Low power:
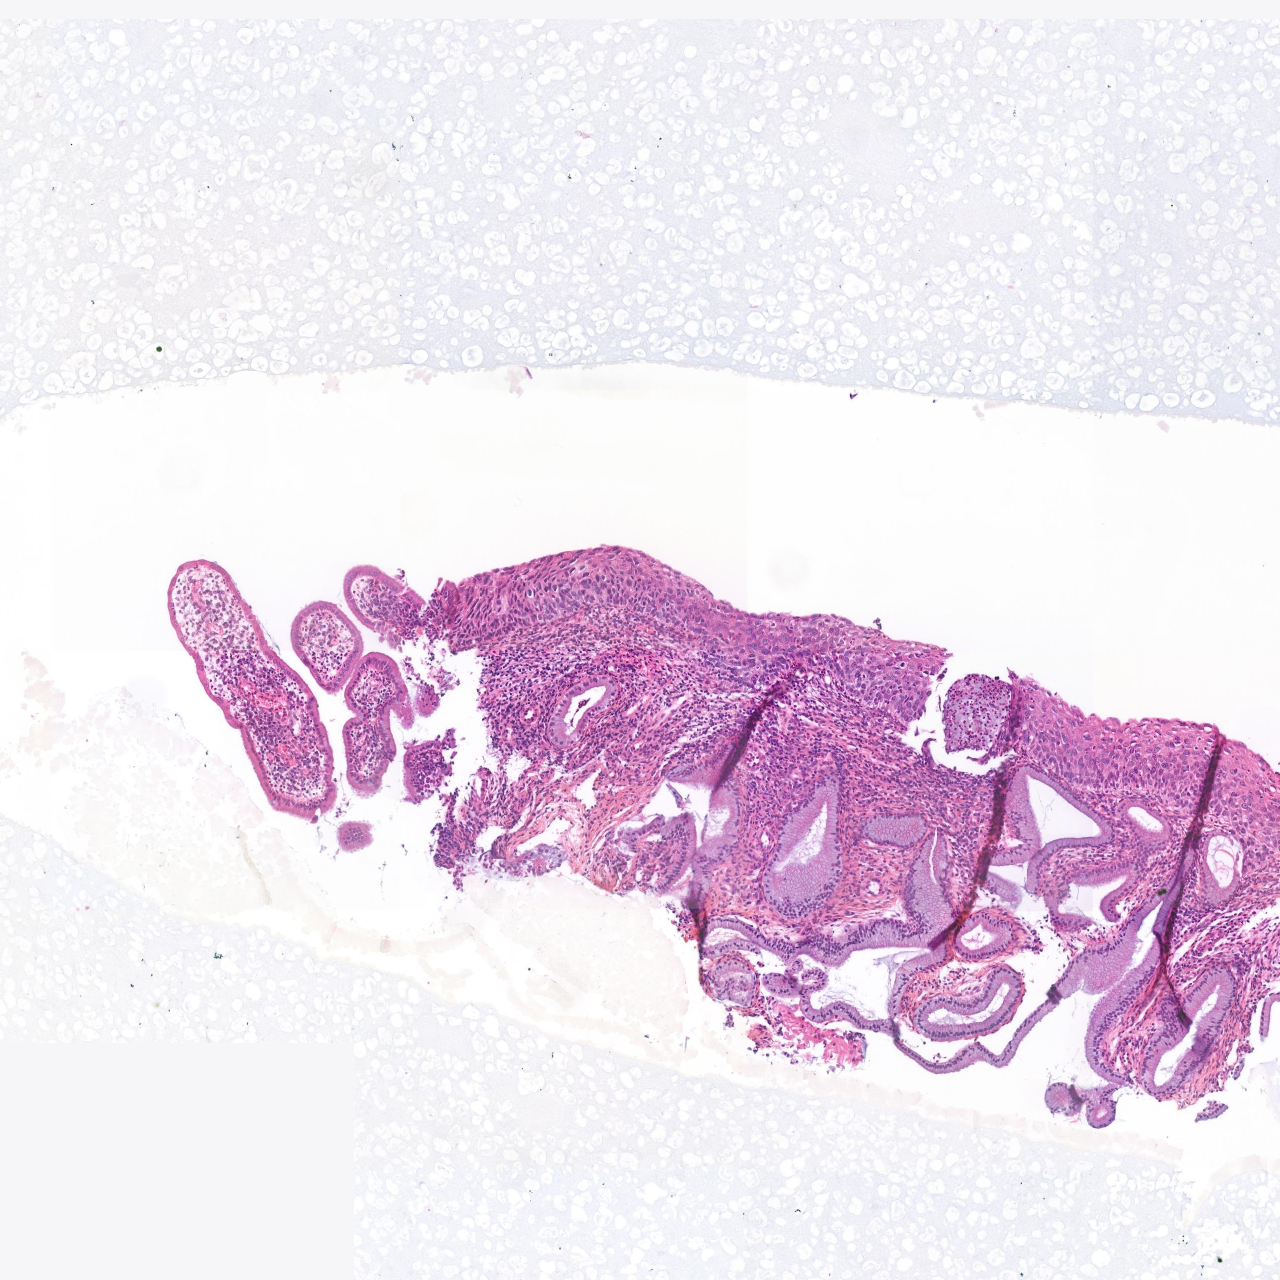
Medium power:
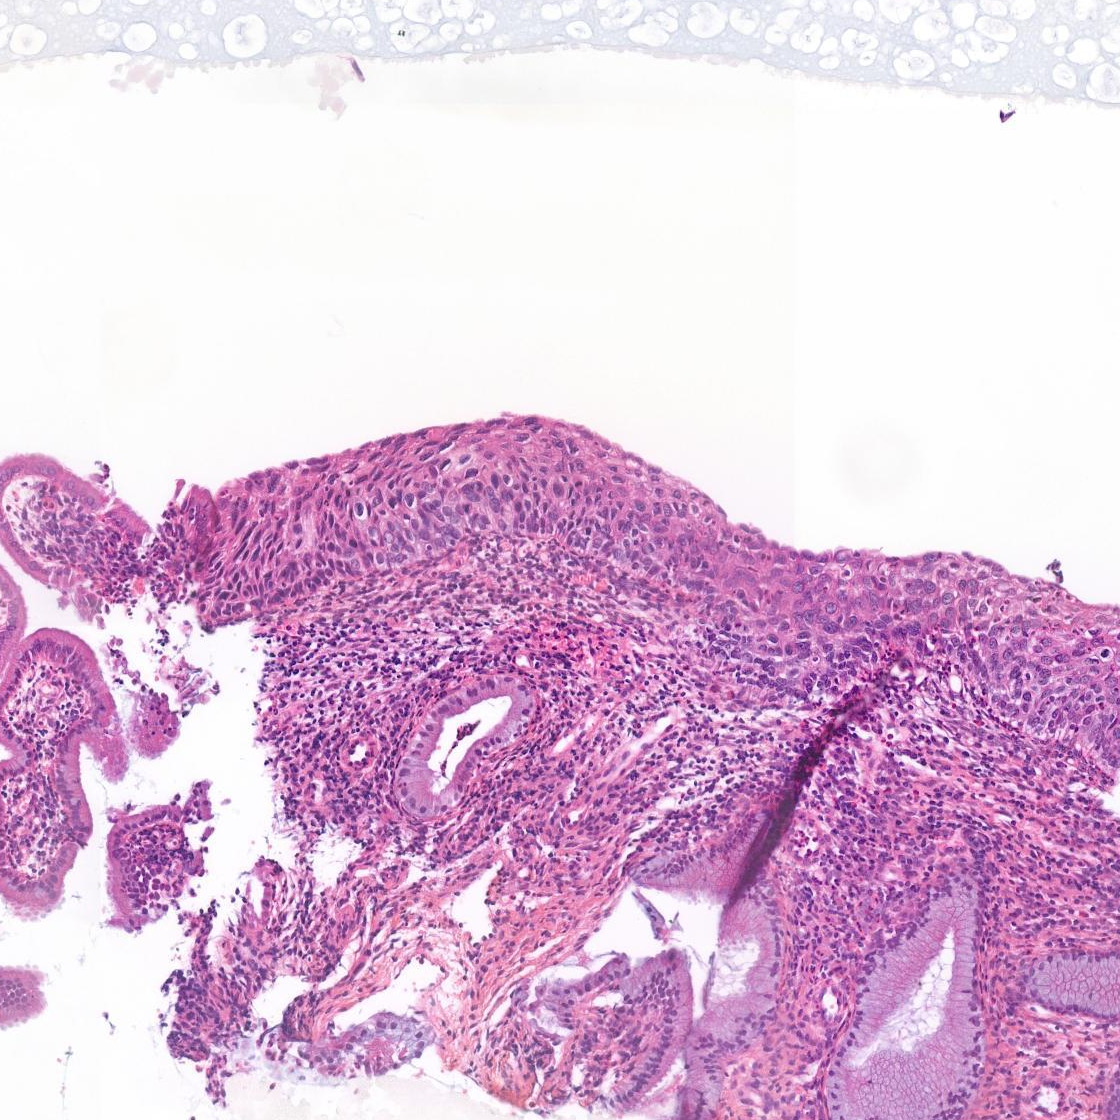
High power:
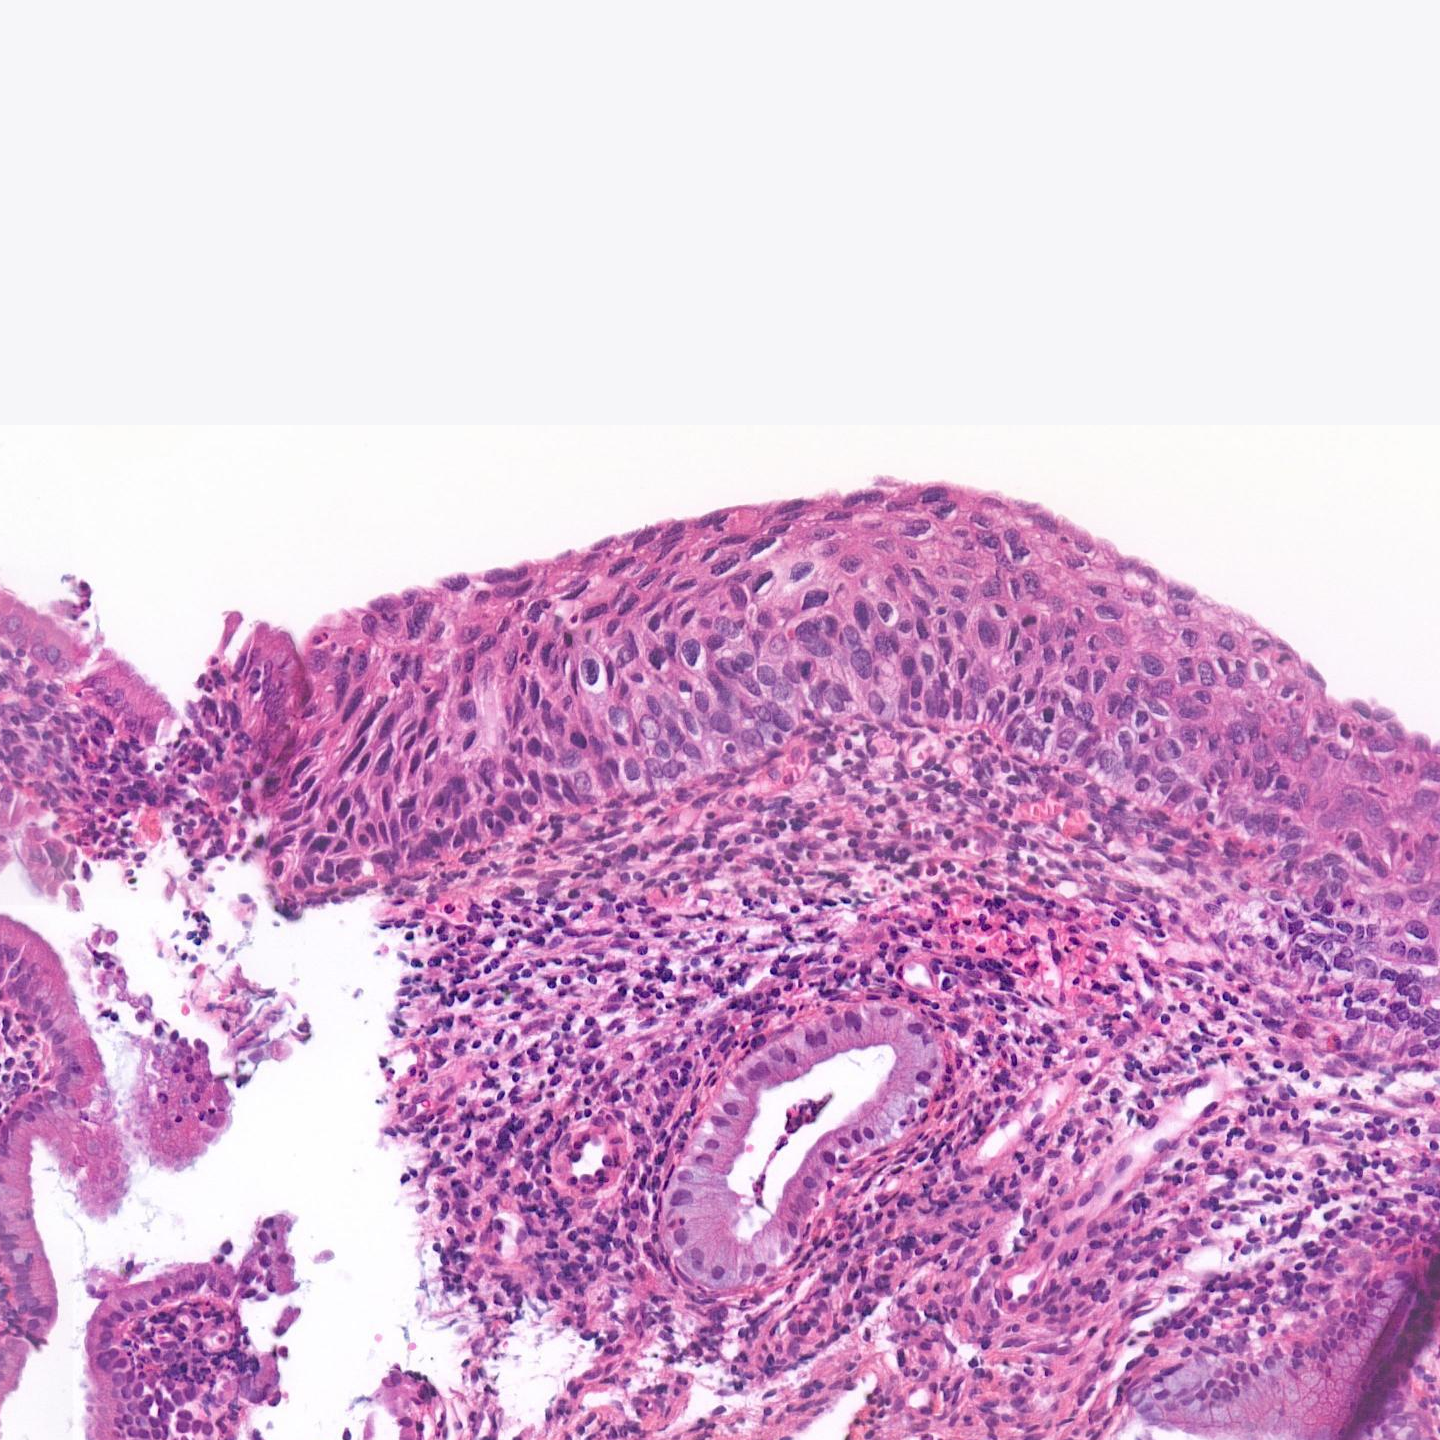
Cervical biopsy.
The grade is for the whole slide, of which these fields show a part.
High-grade squamous intraepithelial lesion.